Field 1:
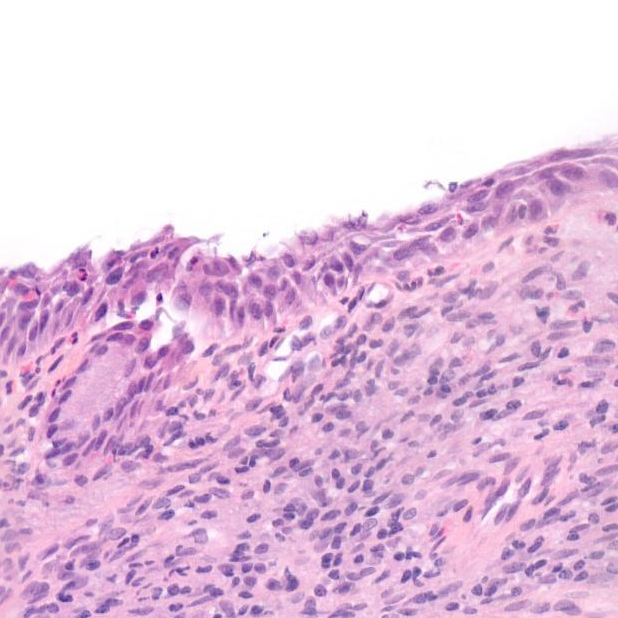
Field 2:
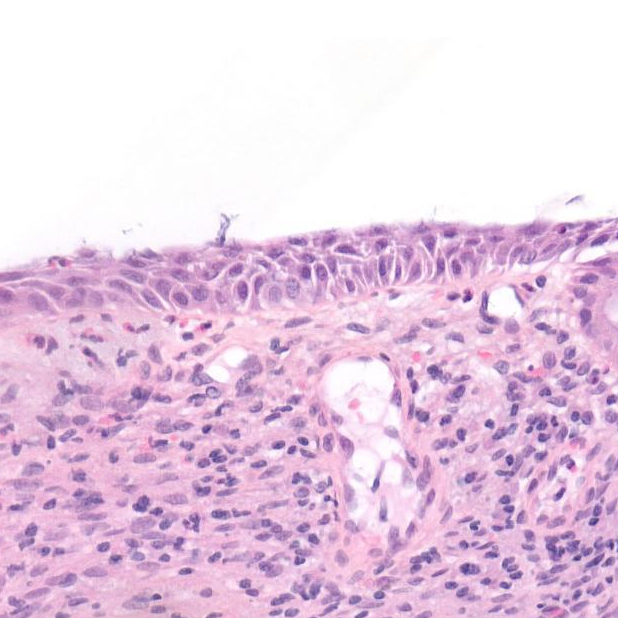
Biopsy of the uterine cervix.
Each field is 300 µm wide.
Field 1: benign.
Field 2: benign.